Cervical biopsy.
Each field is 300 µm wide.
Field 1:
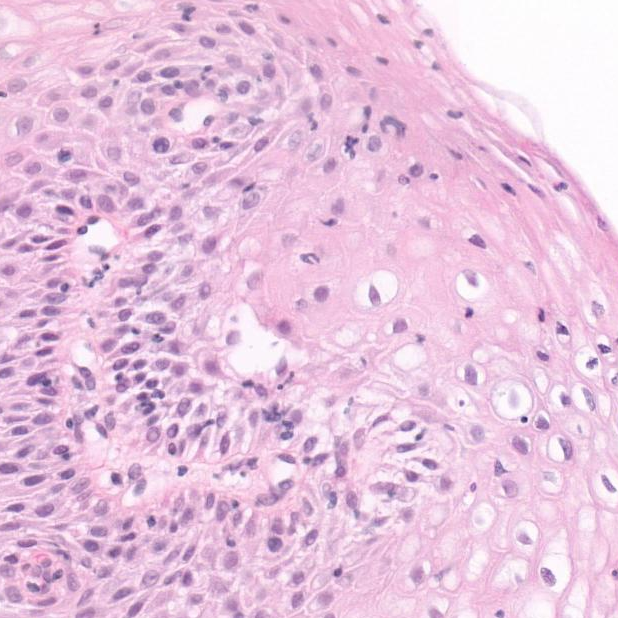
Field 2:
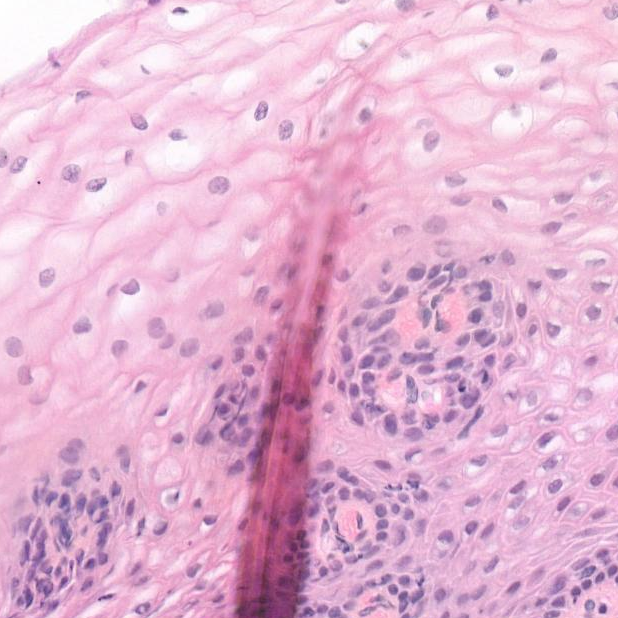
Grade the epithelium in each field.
Field 1: benign (normal or subnormal).
Field 2: benign (normal or subnormal).